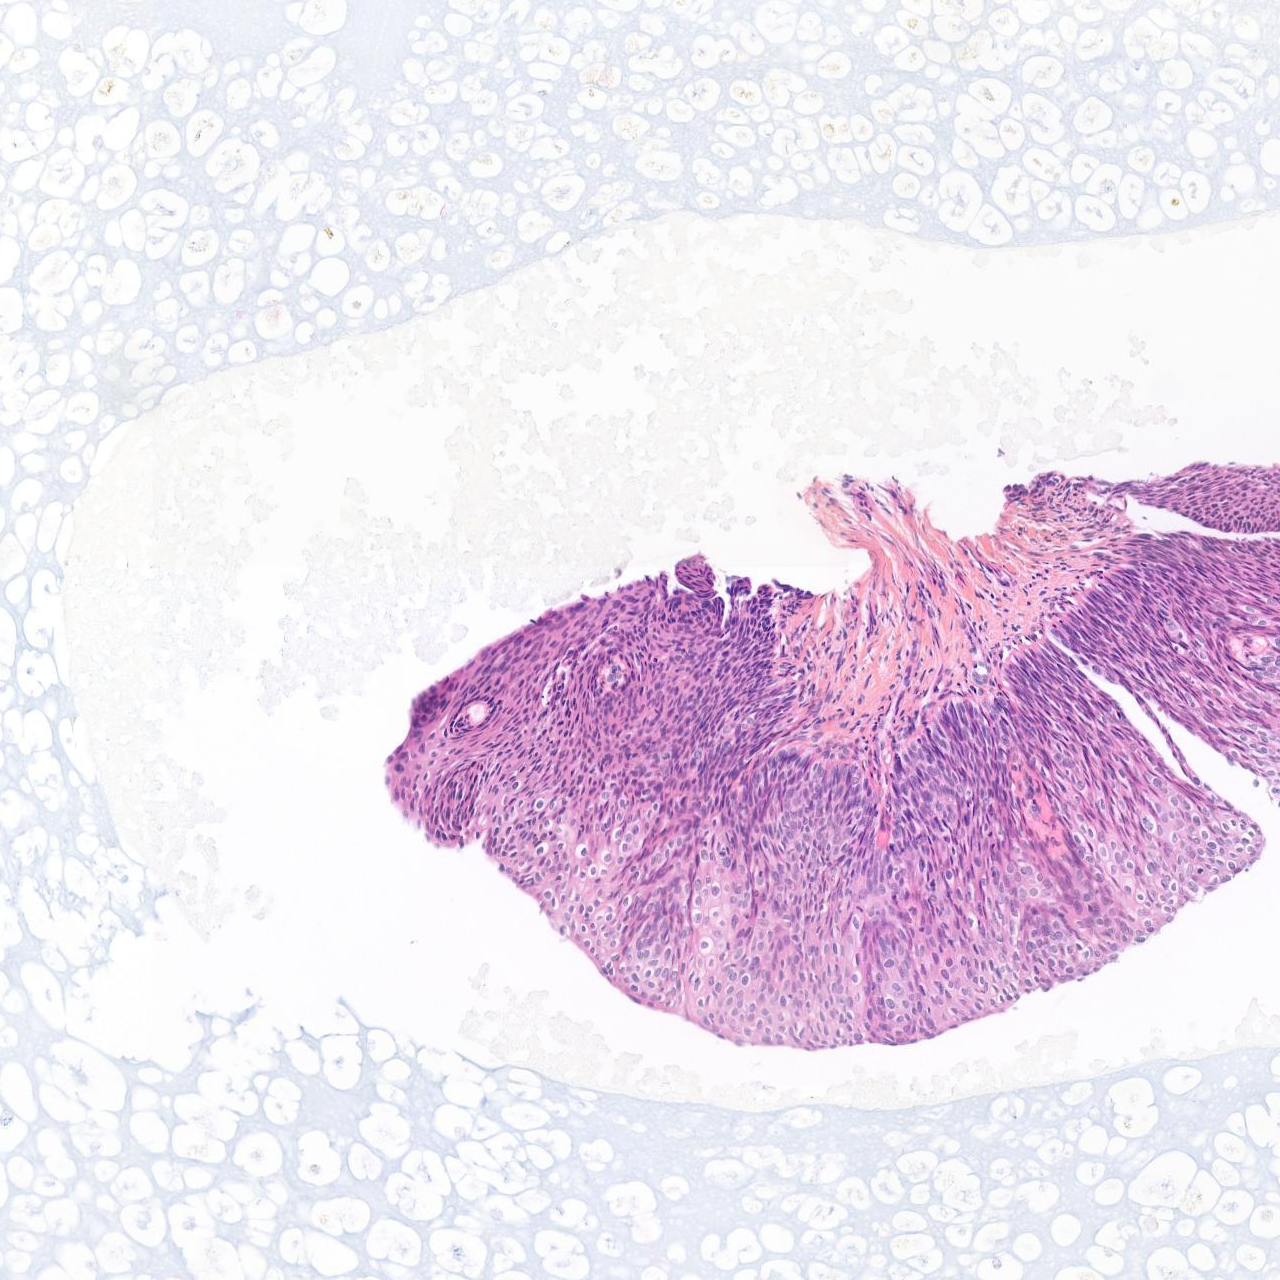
Biopsy of the uterine cervix.
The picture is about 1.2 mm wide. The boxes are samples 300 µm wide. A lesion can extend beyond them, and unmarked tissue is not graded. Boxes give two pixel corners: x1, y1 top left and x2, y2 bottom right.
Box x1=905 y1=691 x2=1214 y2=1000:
High-grade squamous intraepithelial lesion.
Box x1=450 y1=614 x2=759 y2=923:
High-grade squamous intraepithelial lesion.